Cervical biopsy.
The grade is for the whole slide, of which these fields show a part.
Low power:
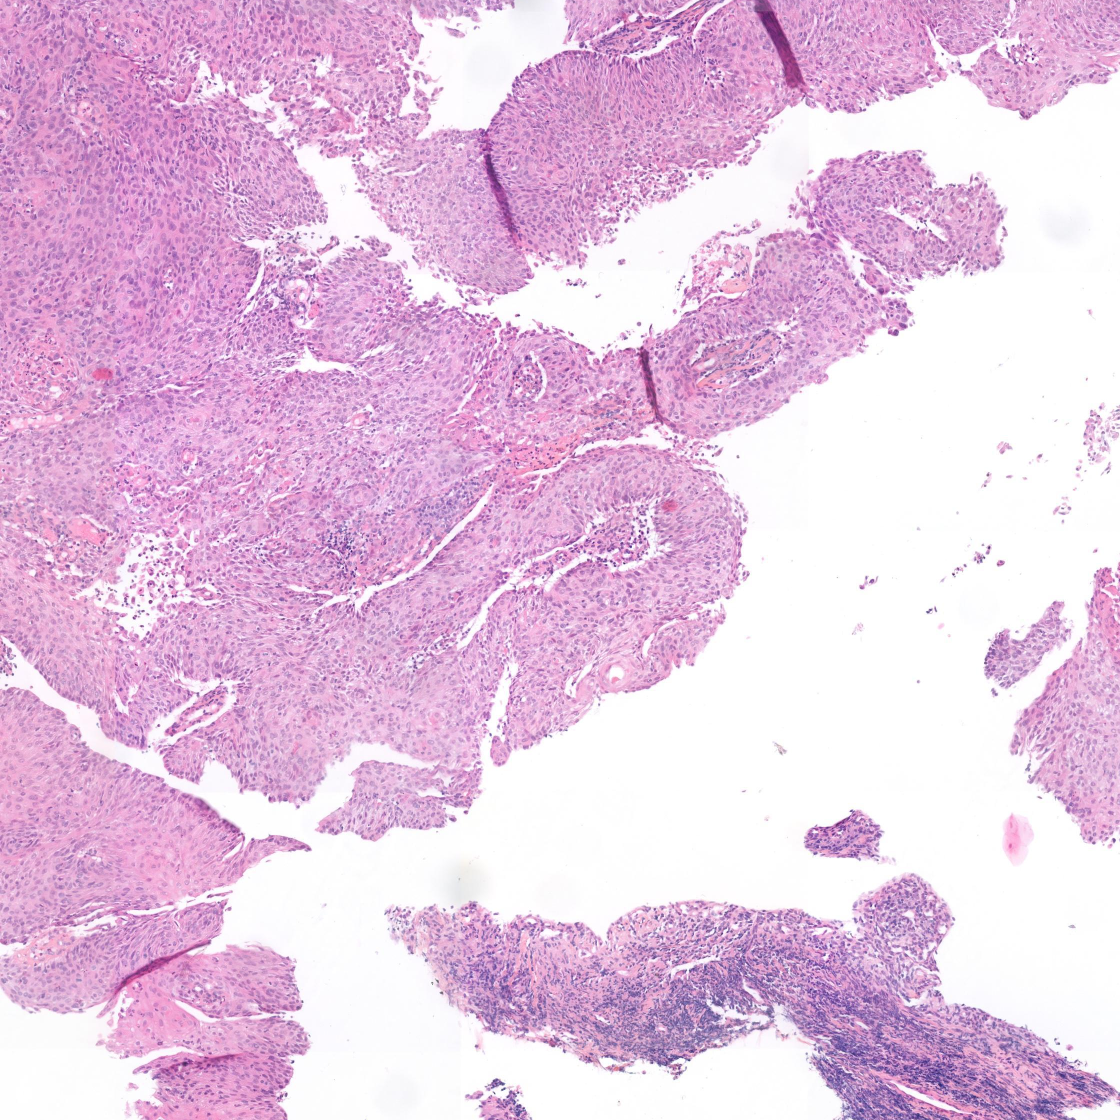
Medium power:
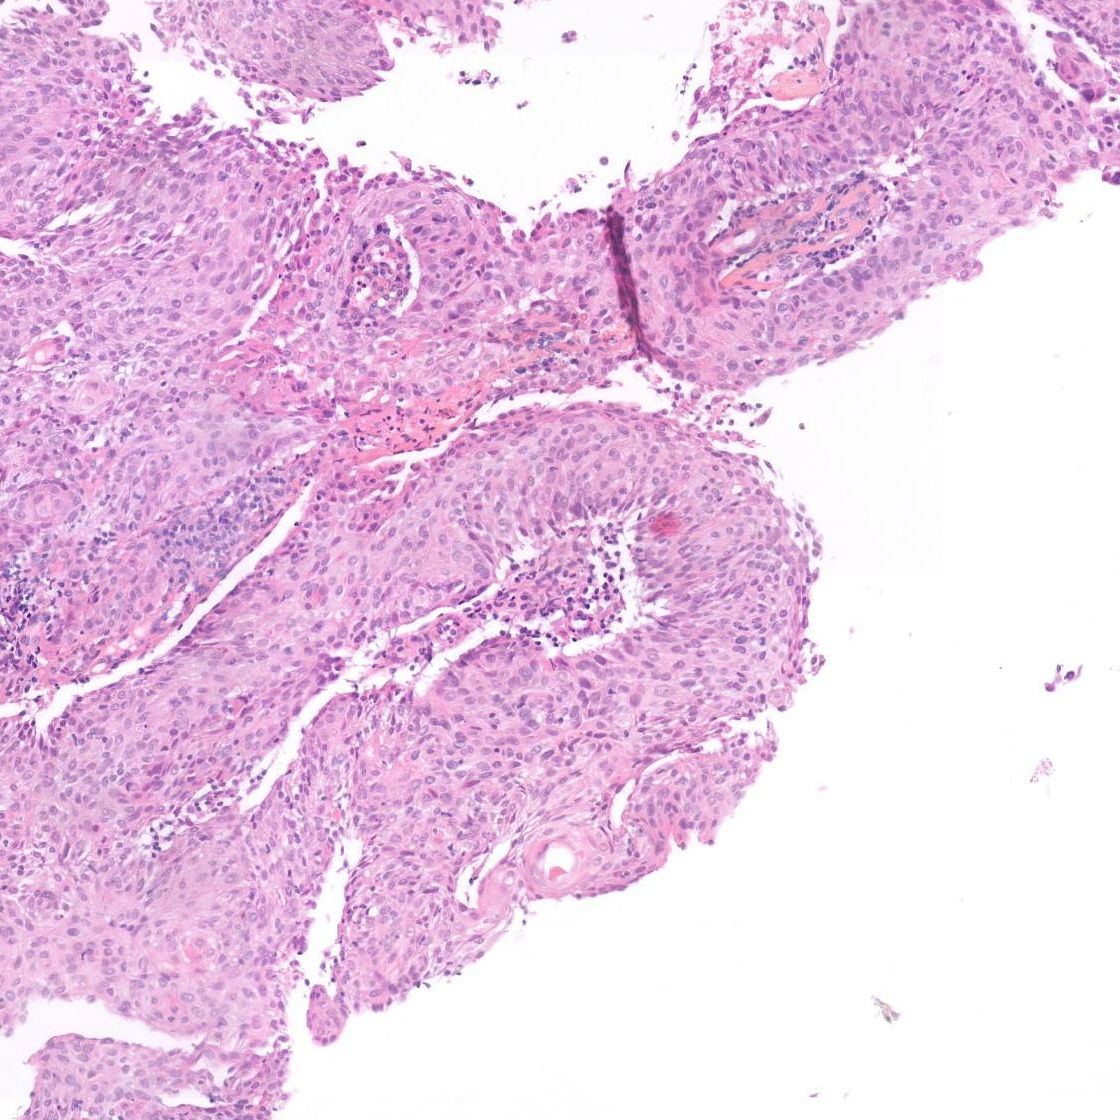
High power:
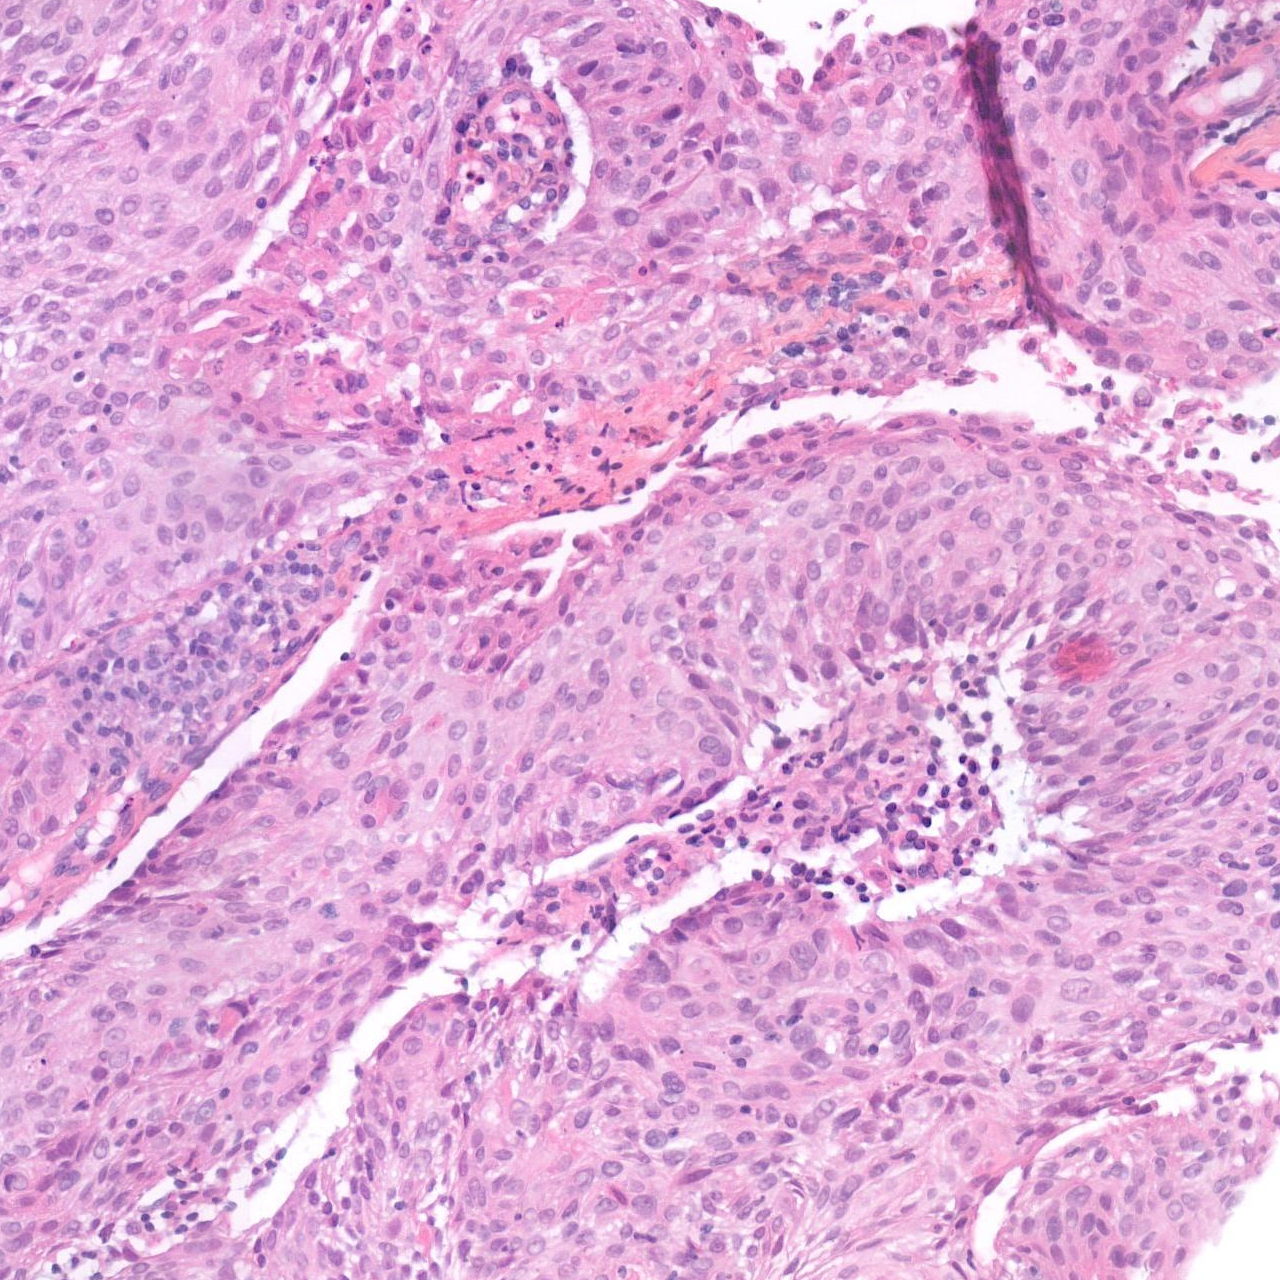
Invasive cancer (squamous carcinoma).